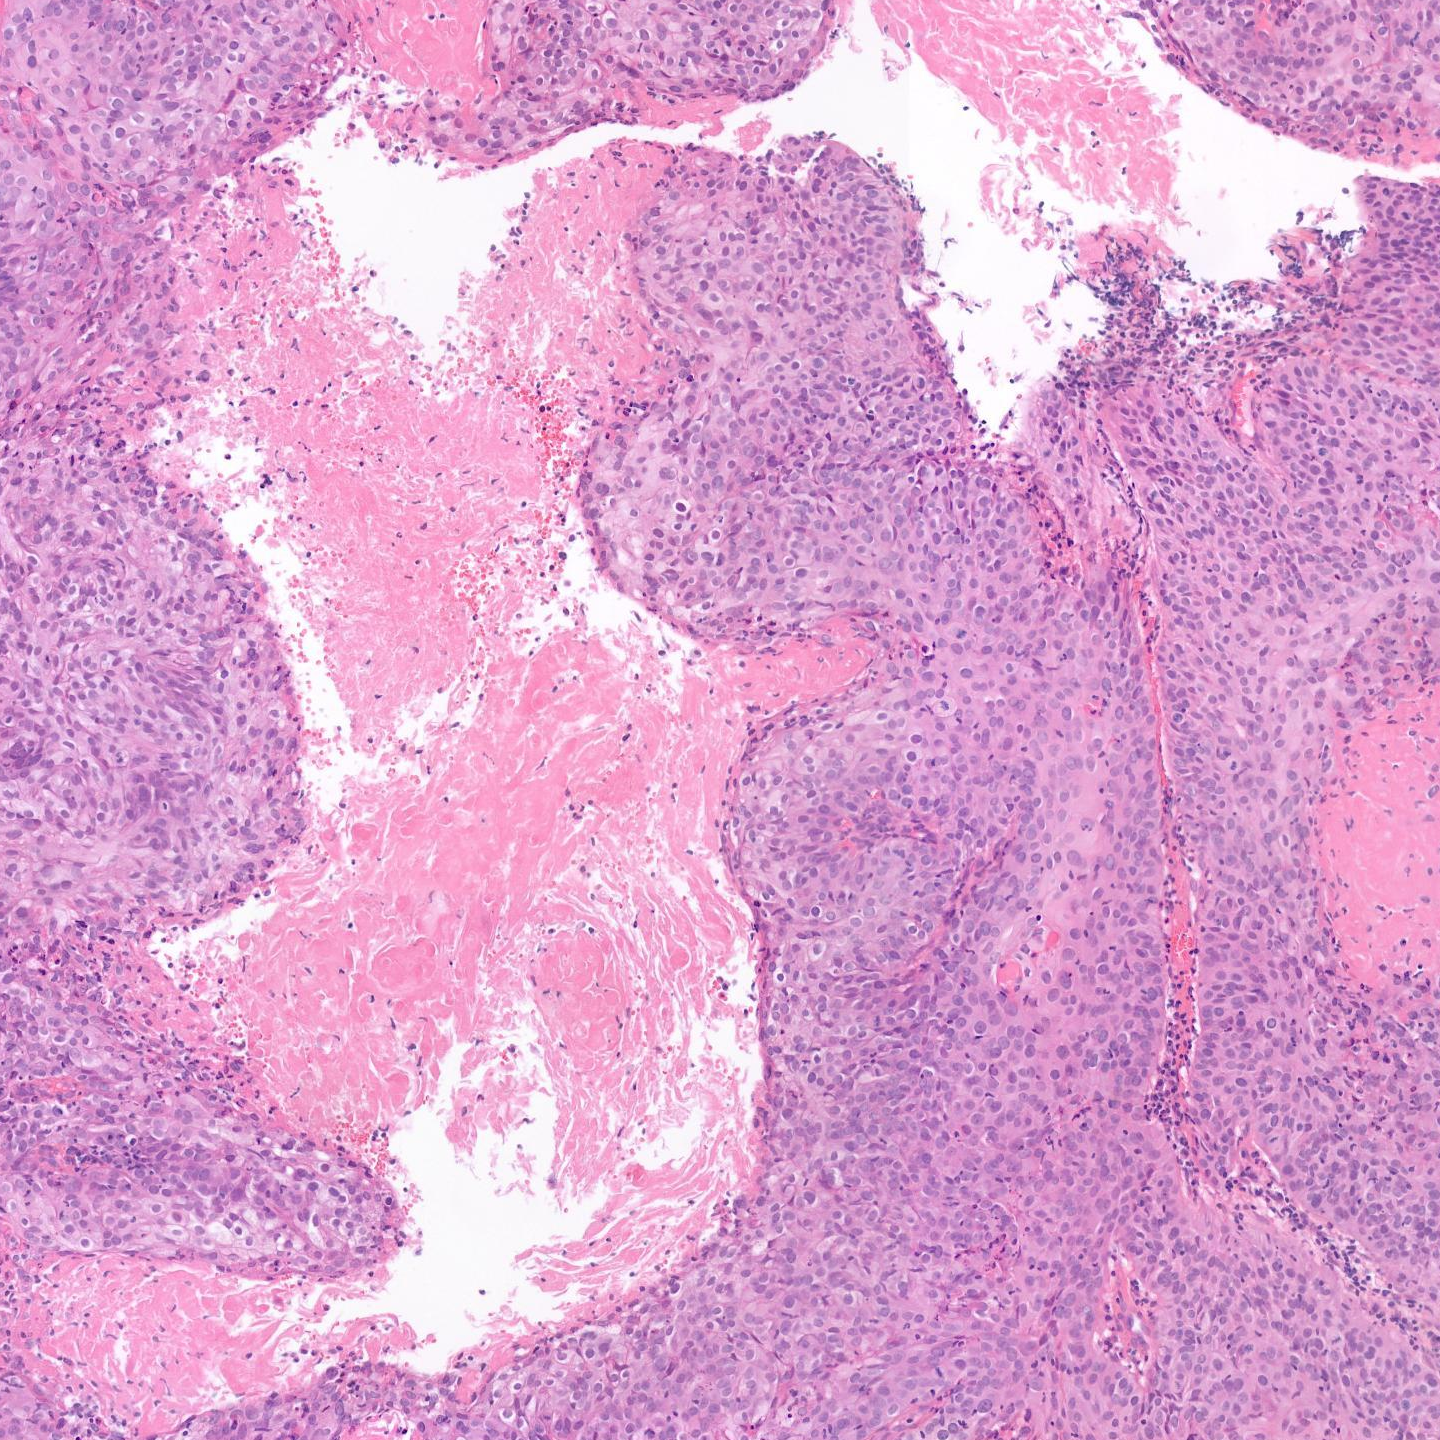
Cervical biopsy.
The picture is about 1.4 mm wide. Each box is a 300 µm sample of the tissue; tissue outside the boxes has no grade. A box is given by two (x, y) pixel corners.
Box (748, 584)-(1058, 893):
Invasive squamous carcinoma.